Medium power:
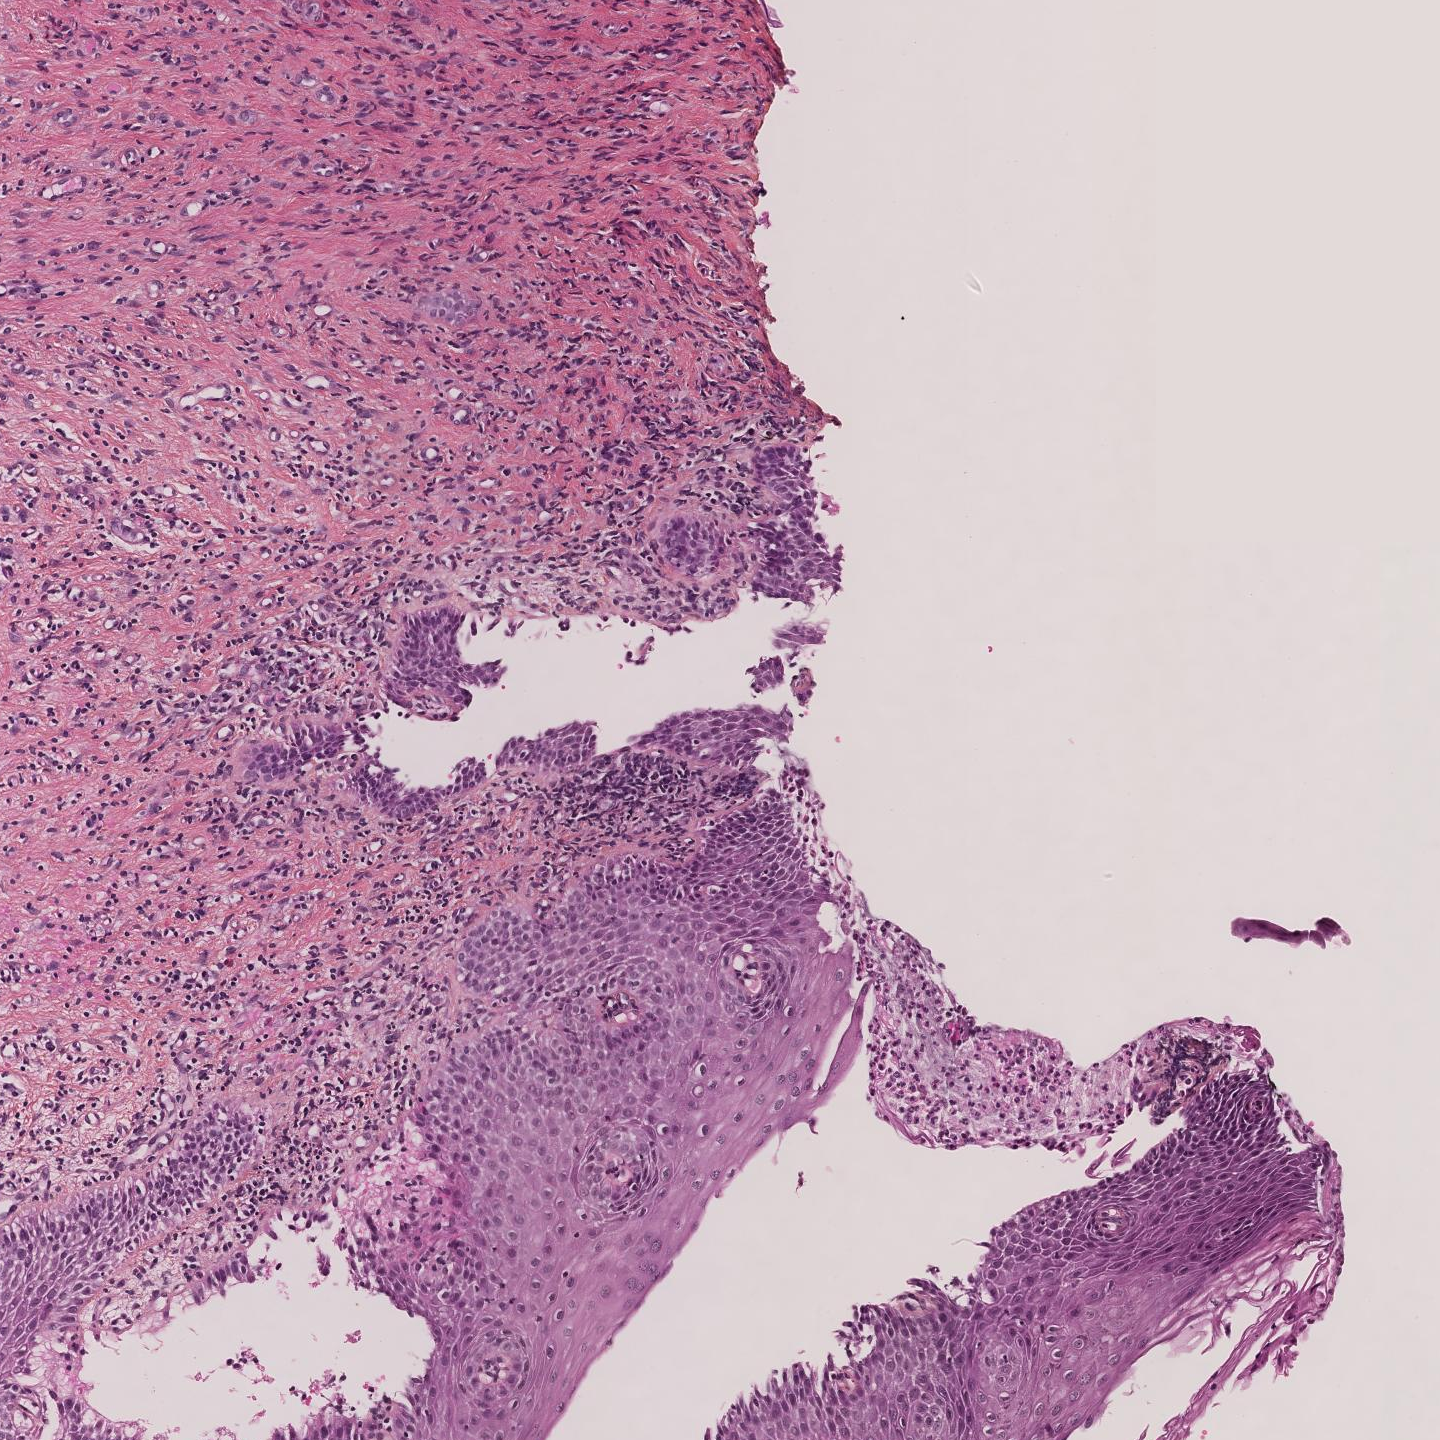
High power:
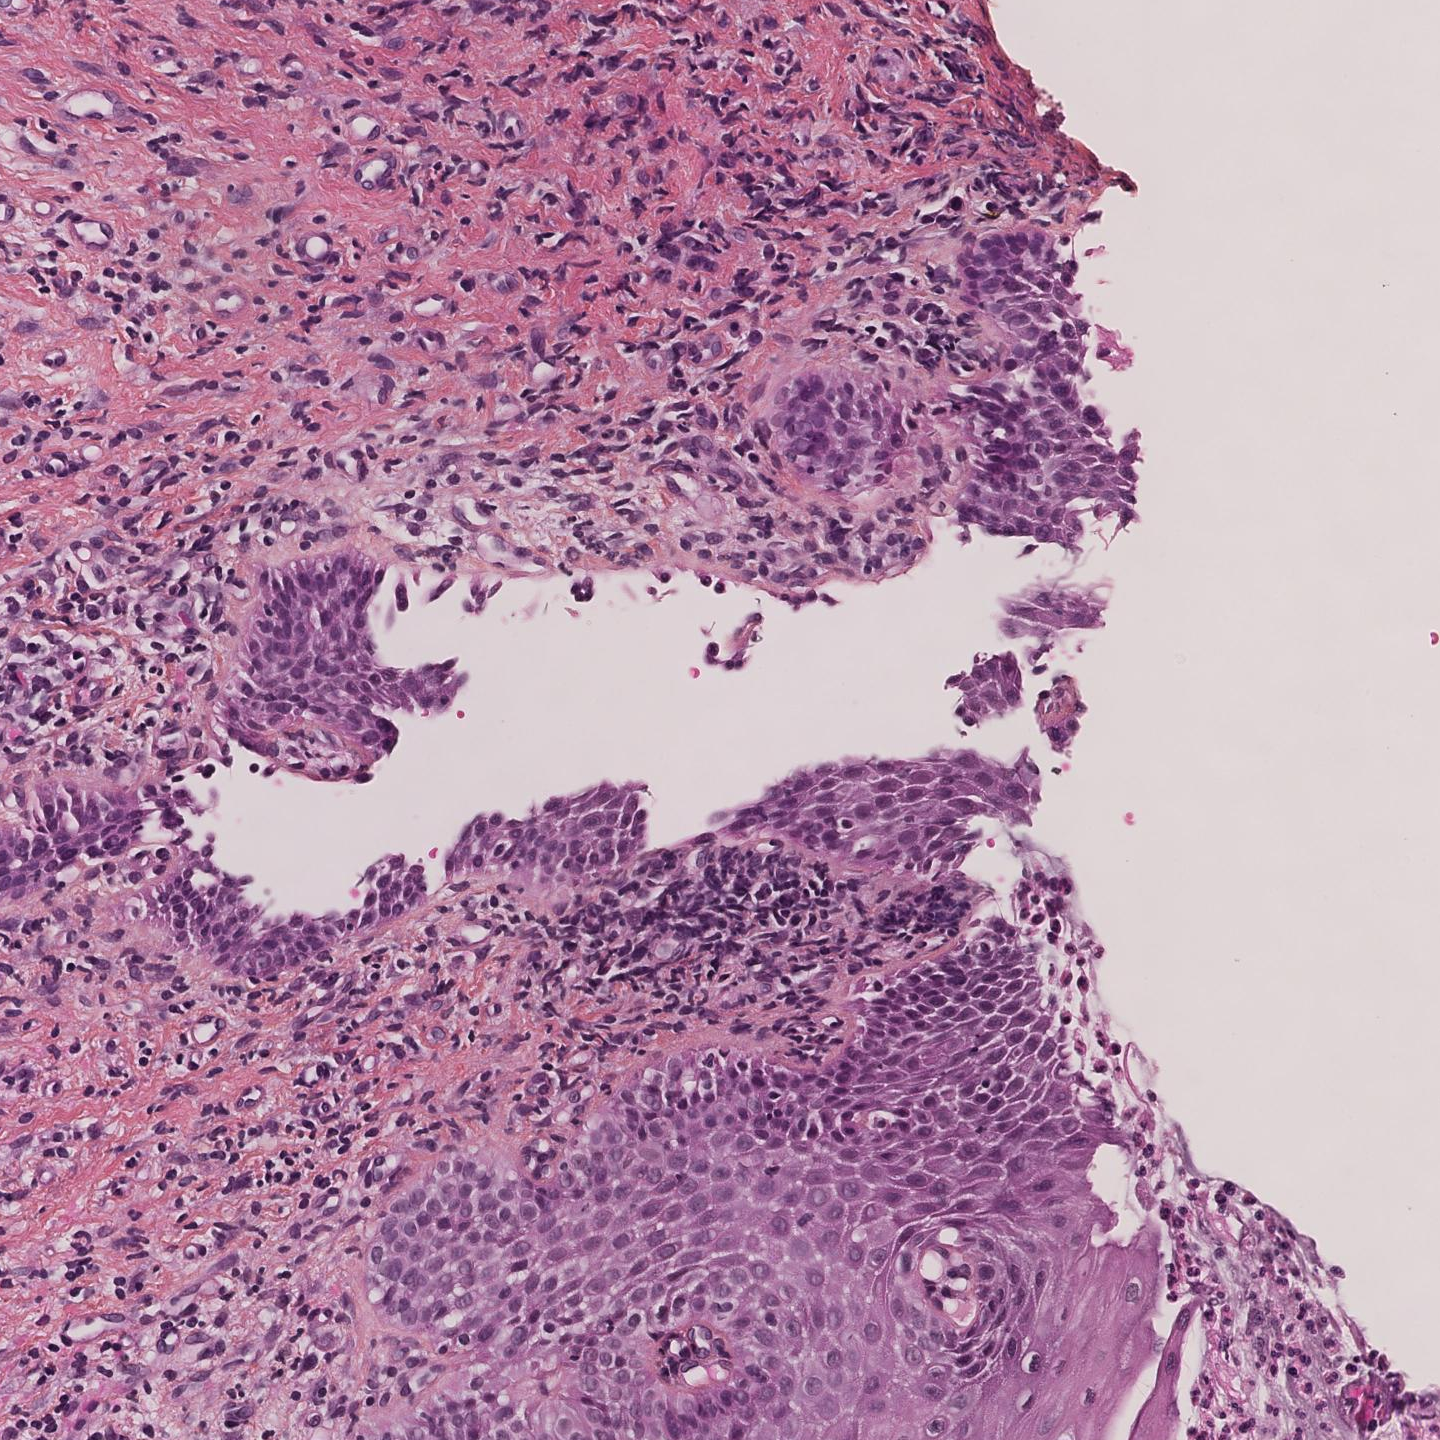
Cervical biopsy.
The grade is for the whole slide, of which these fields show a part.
Most severe finding on the slide: HSIL (high-grade squamous intraepithelial lesion).